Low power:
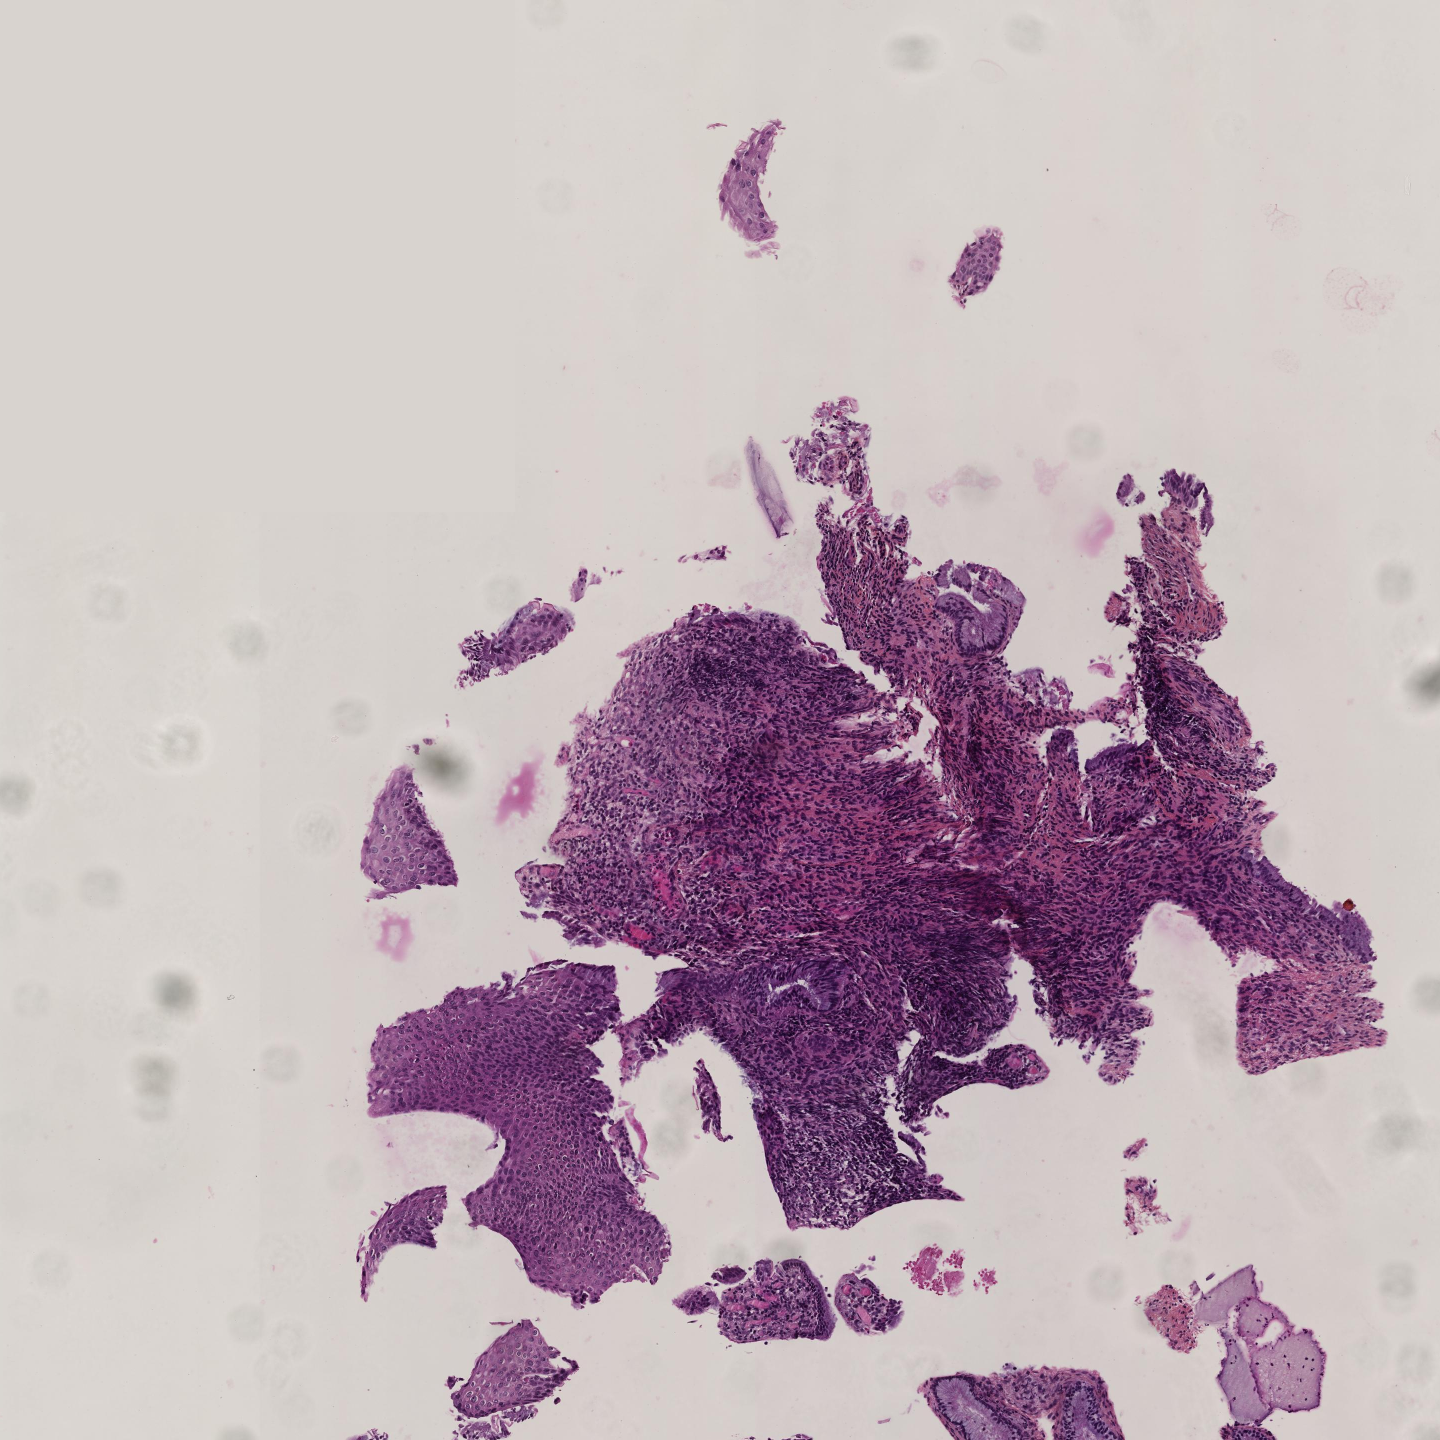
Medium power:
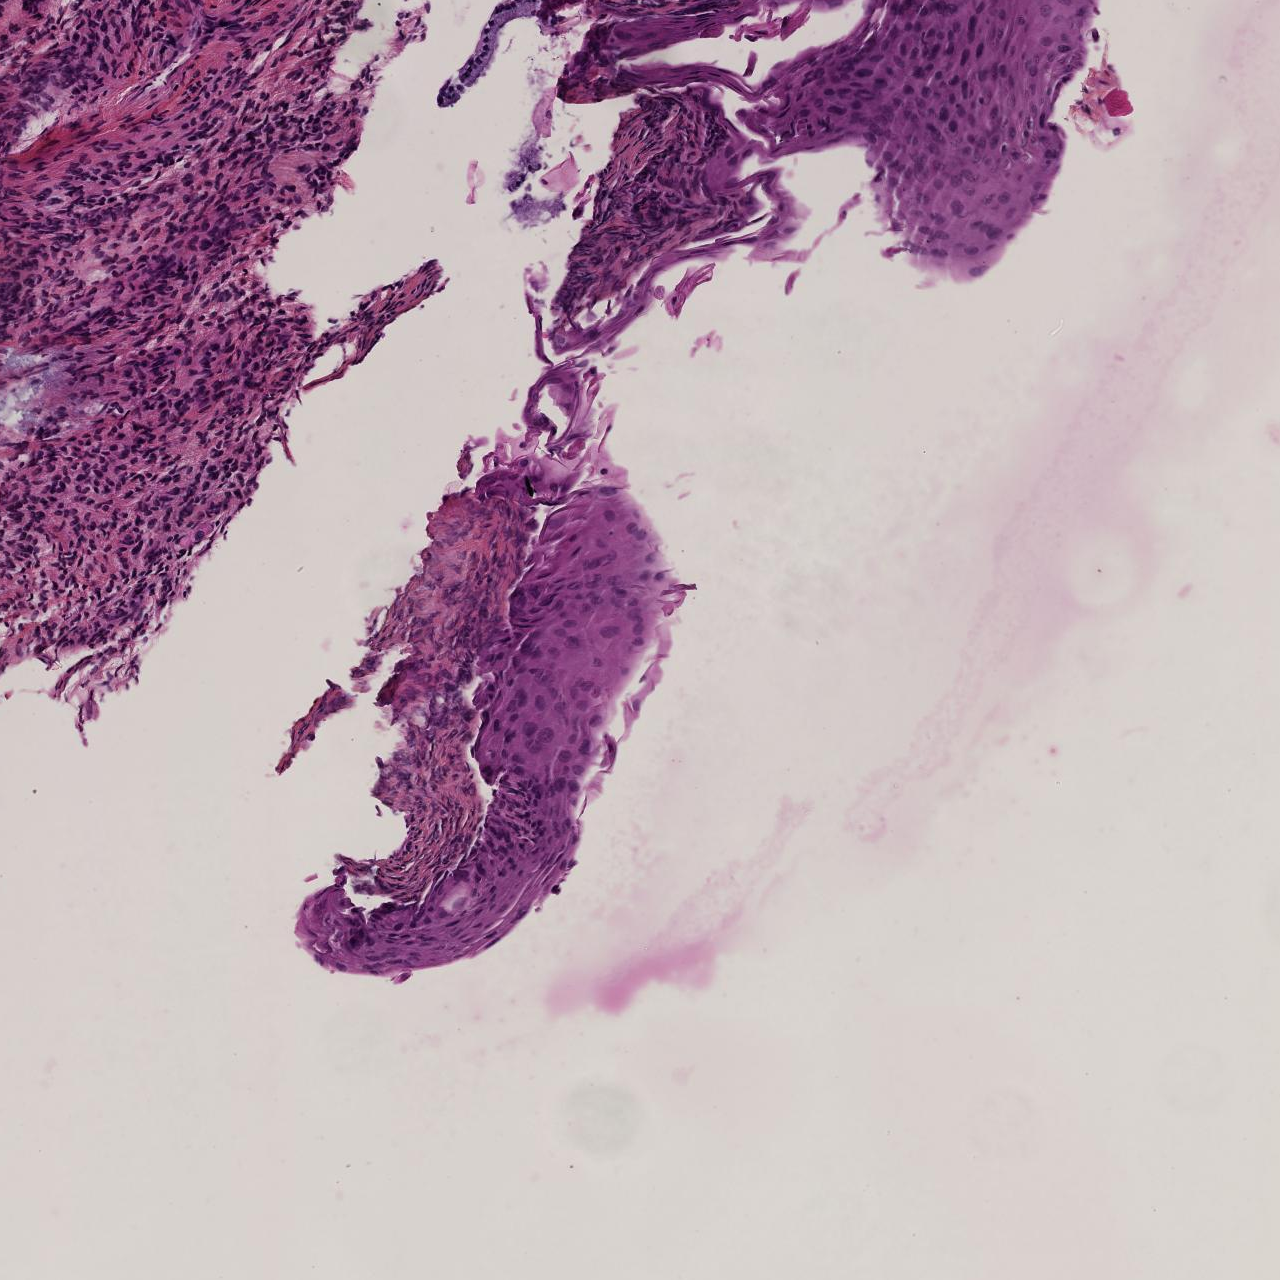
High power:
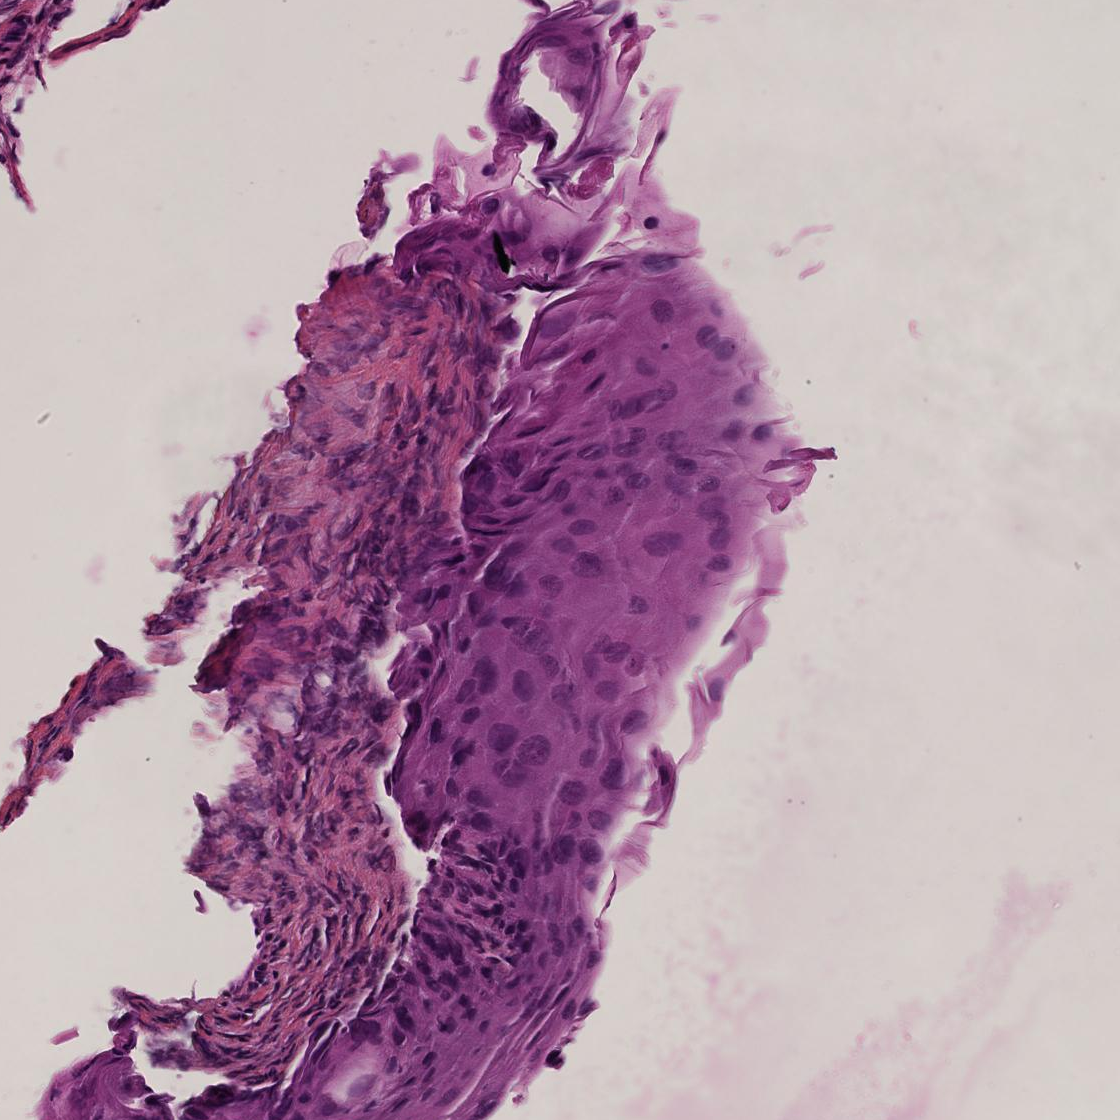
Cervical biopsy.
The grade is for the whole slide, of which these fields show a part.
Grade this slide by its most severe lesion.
Most severe finding on the slide: HSIL (high-grade squamous intraepithelial lesion).